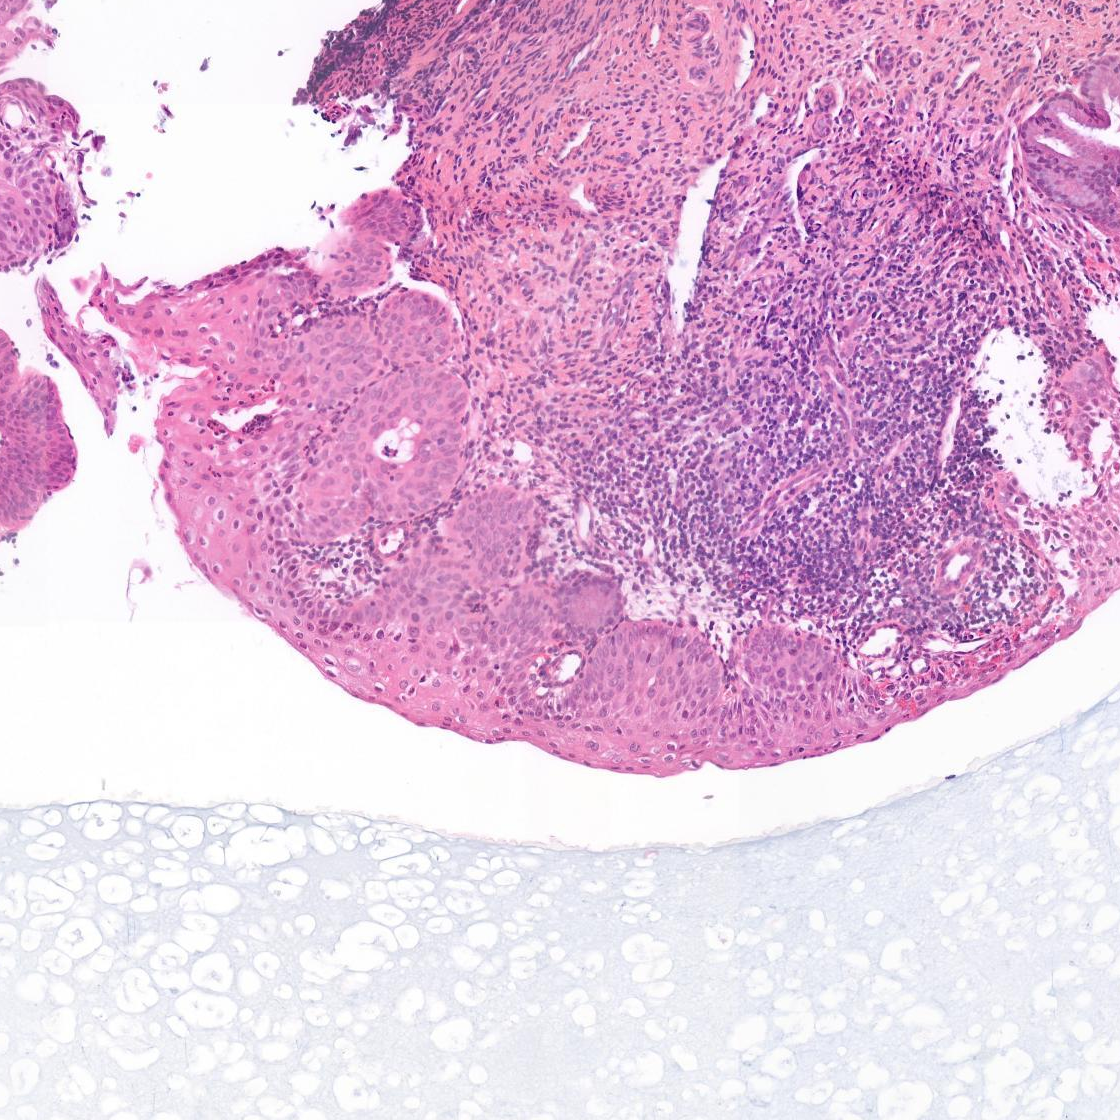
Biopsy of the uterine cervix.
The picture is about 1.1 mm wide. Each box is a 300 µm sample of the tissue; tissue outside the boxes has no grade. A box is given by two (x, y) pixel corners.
LSIL (low-grade squamous intraepithelial lesion): (199, 250)-(508, 560); (554, 491)-(863, 801)